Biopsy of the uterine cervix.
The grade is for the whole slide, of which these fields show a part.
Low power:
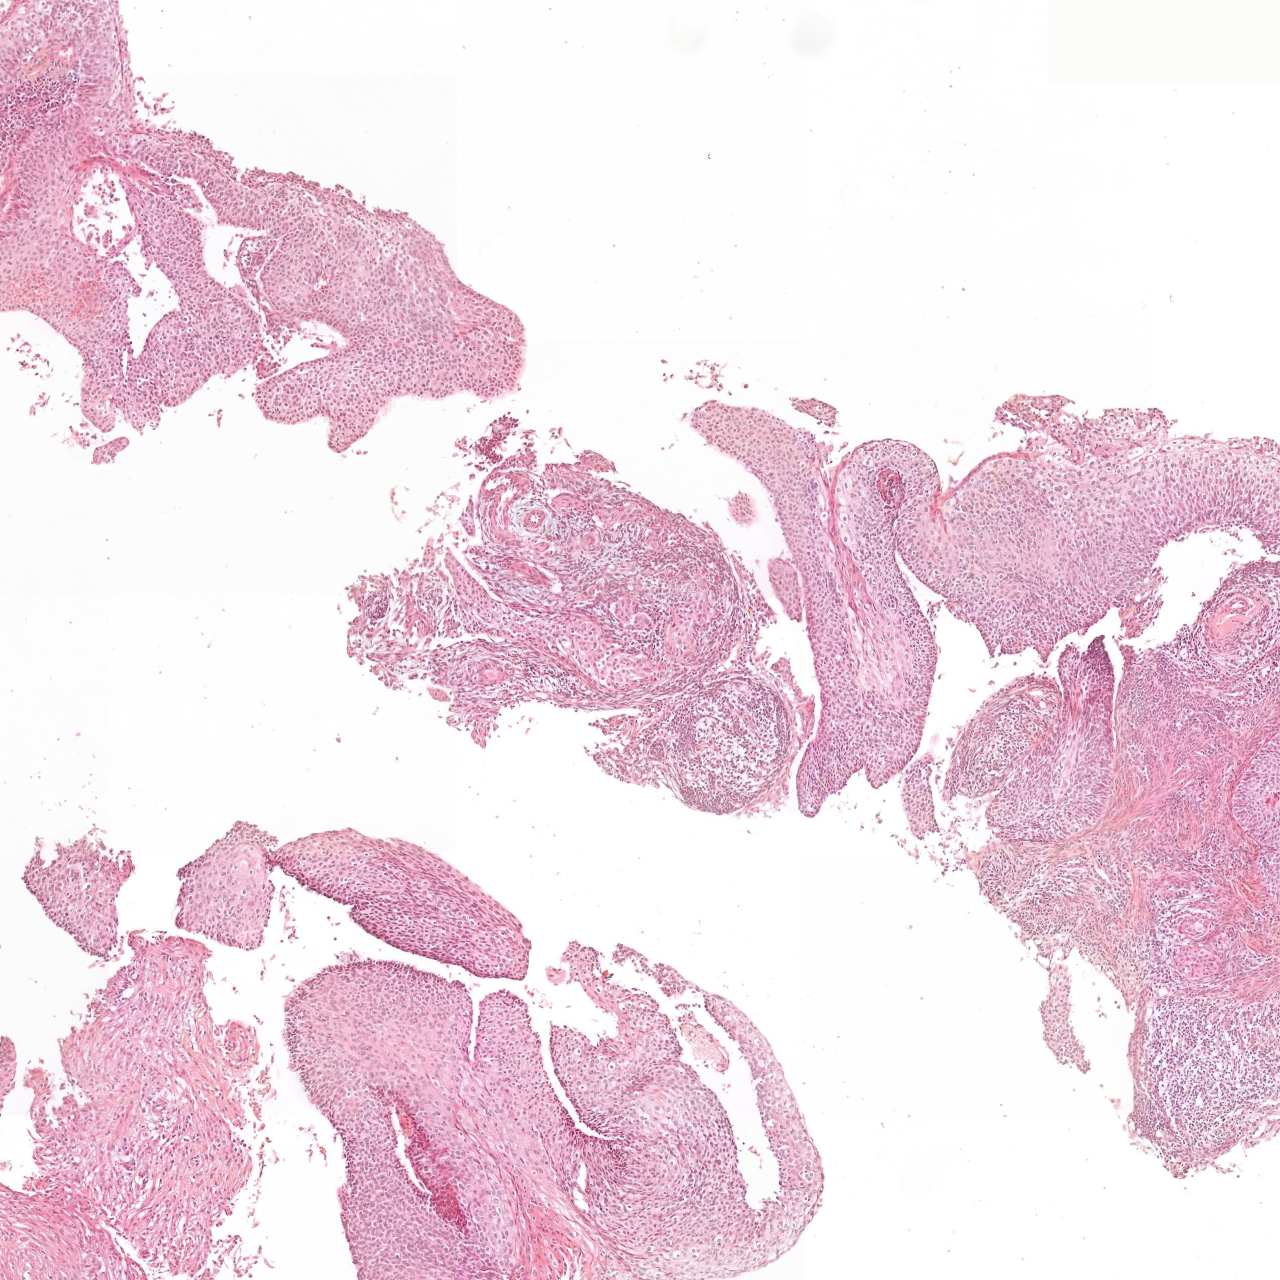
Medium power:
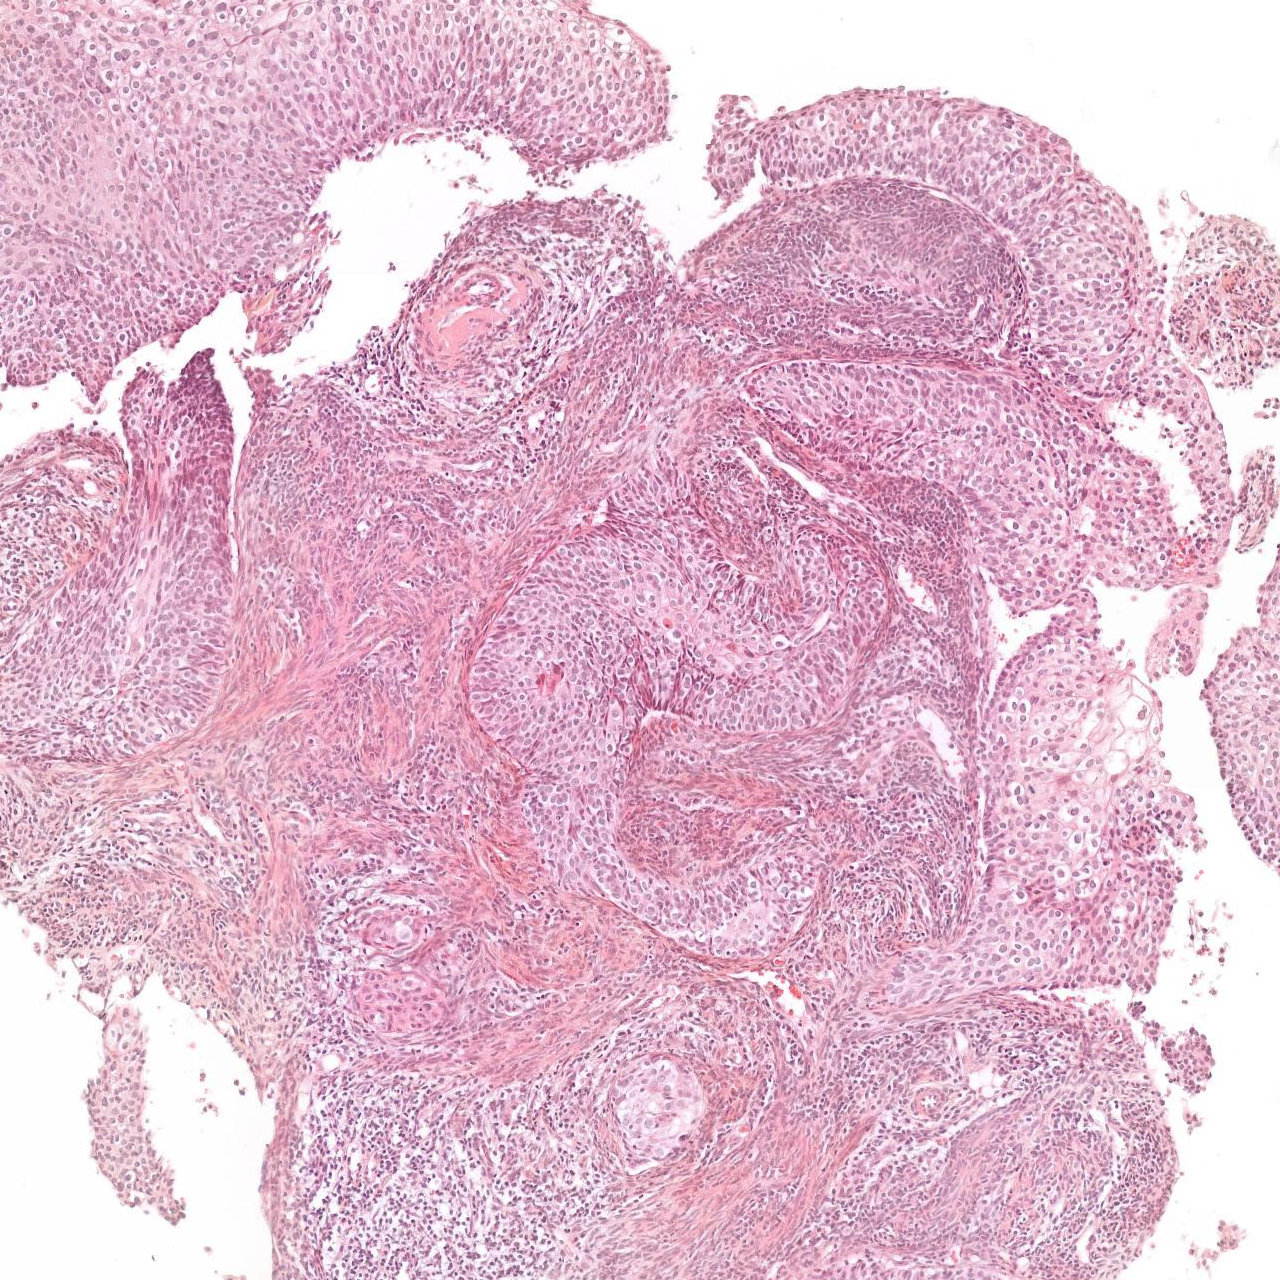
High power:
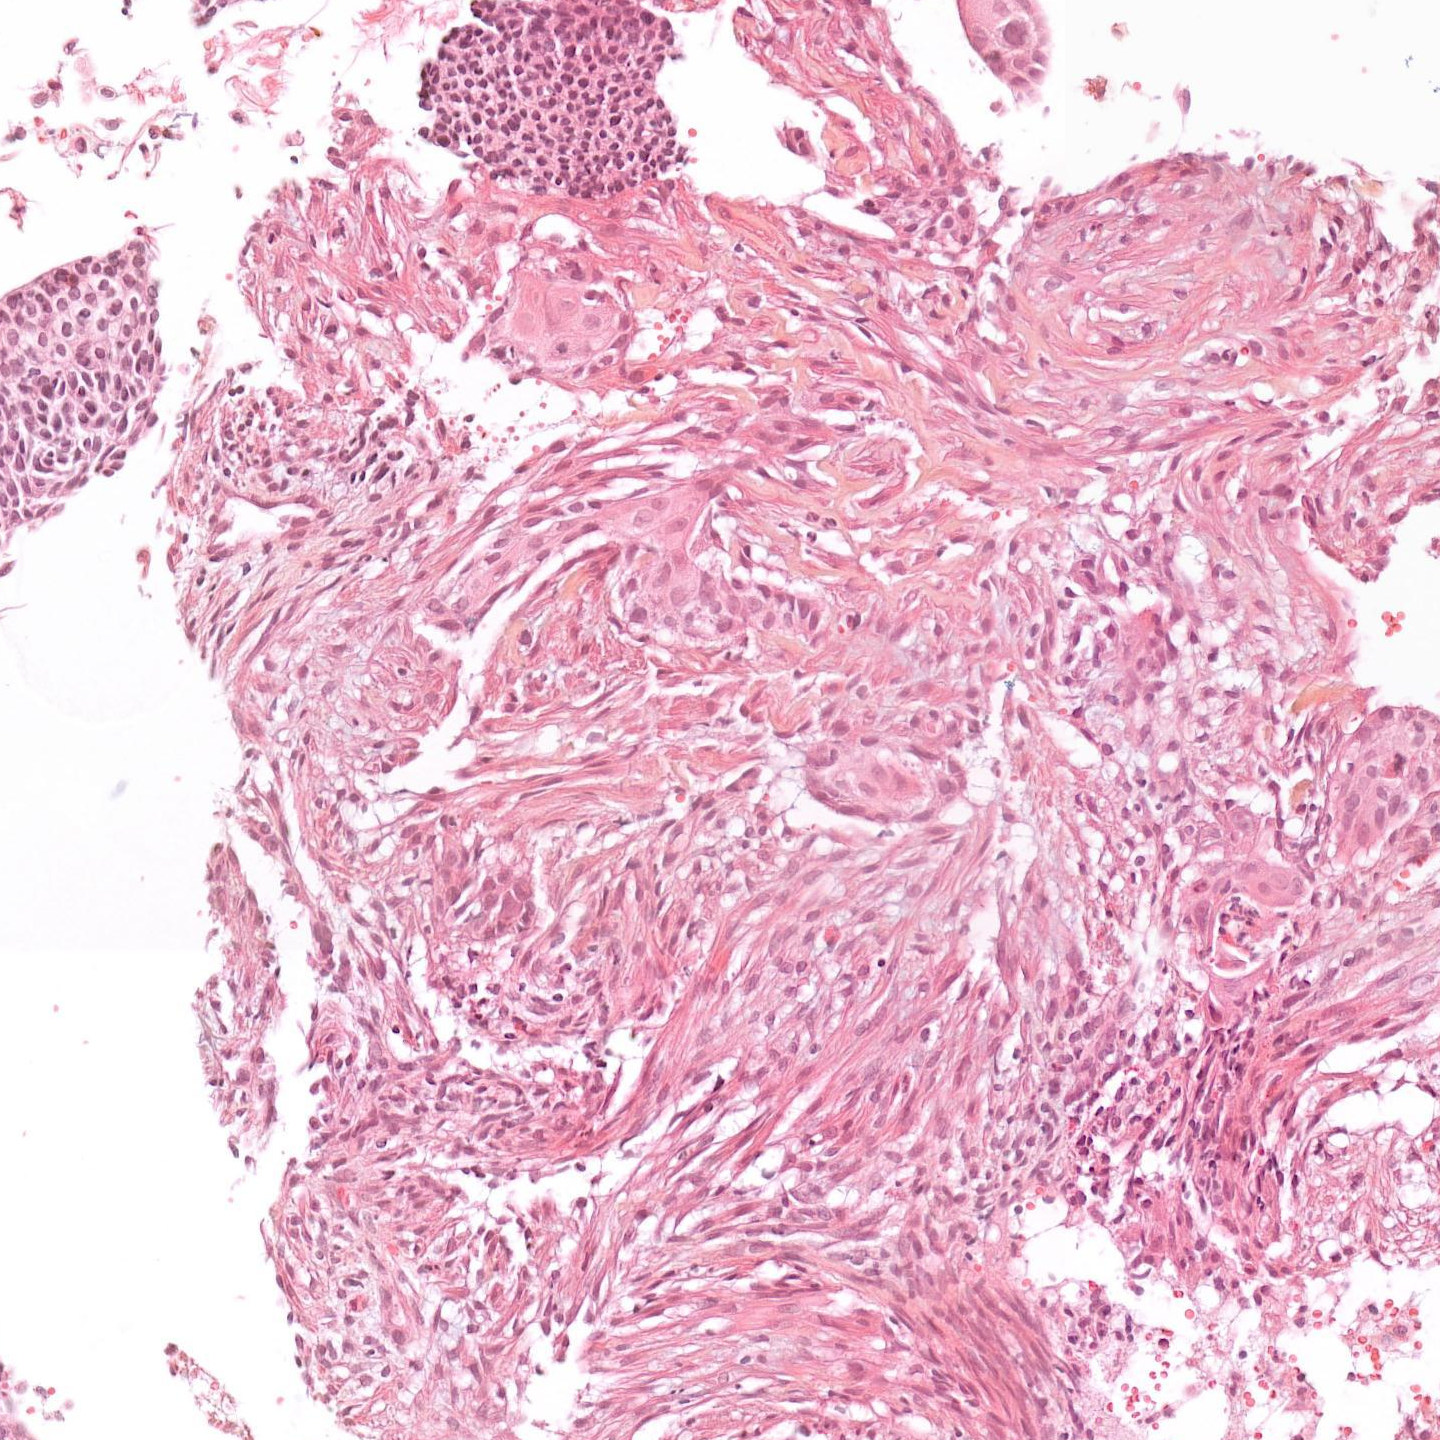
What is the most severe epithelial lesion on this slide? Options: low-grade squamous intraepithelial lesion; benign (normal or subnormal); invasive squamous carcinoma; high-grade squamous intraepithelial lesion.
Invasive squamous carcinoma.